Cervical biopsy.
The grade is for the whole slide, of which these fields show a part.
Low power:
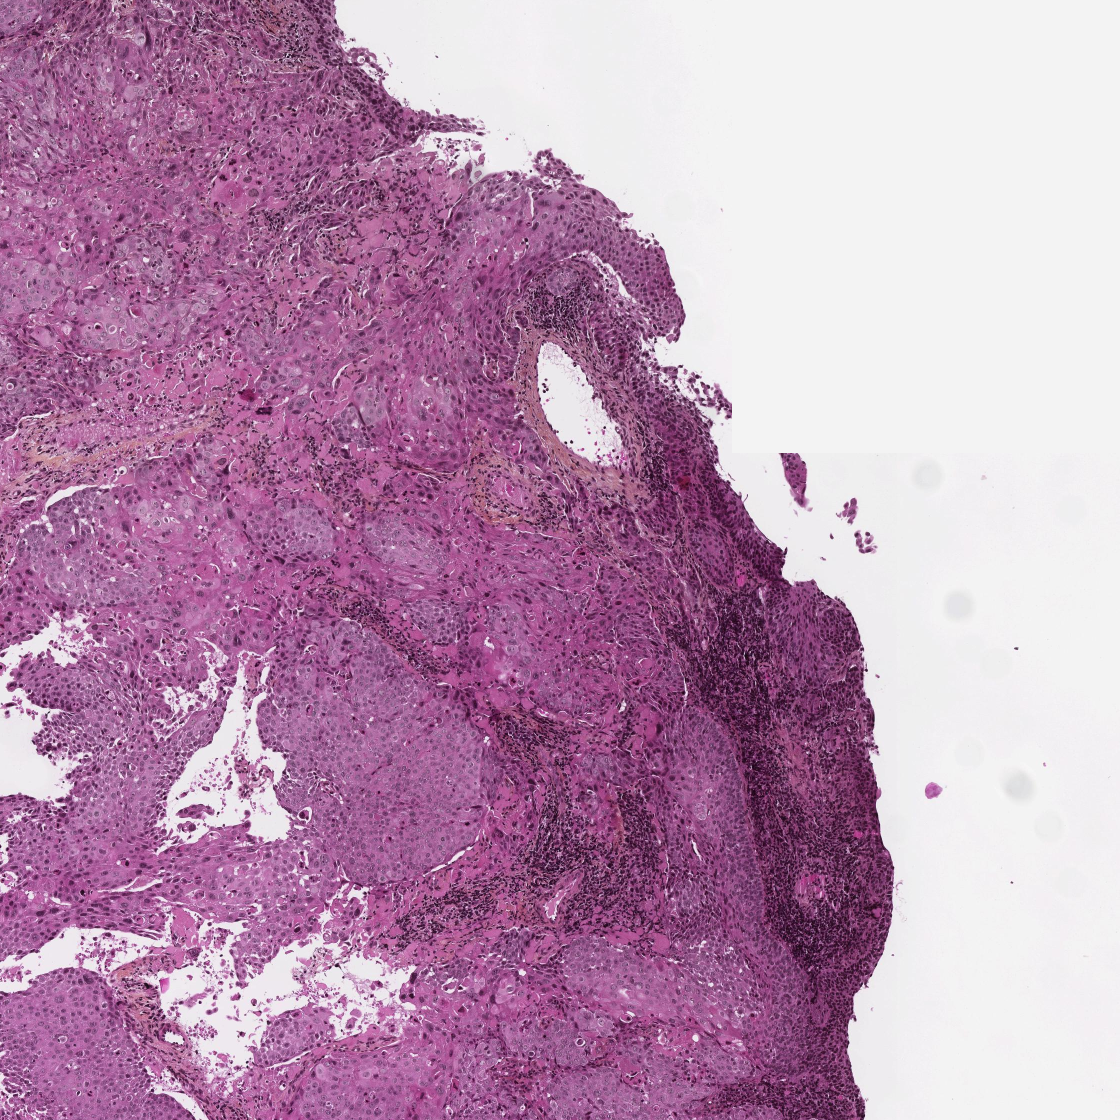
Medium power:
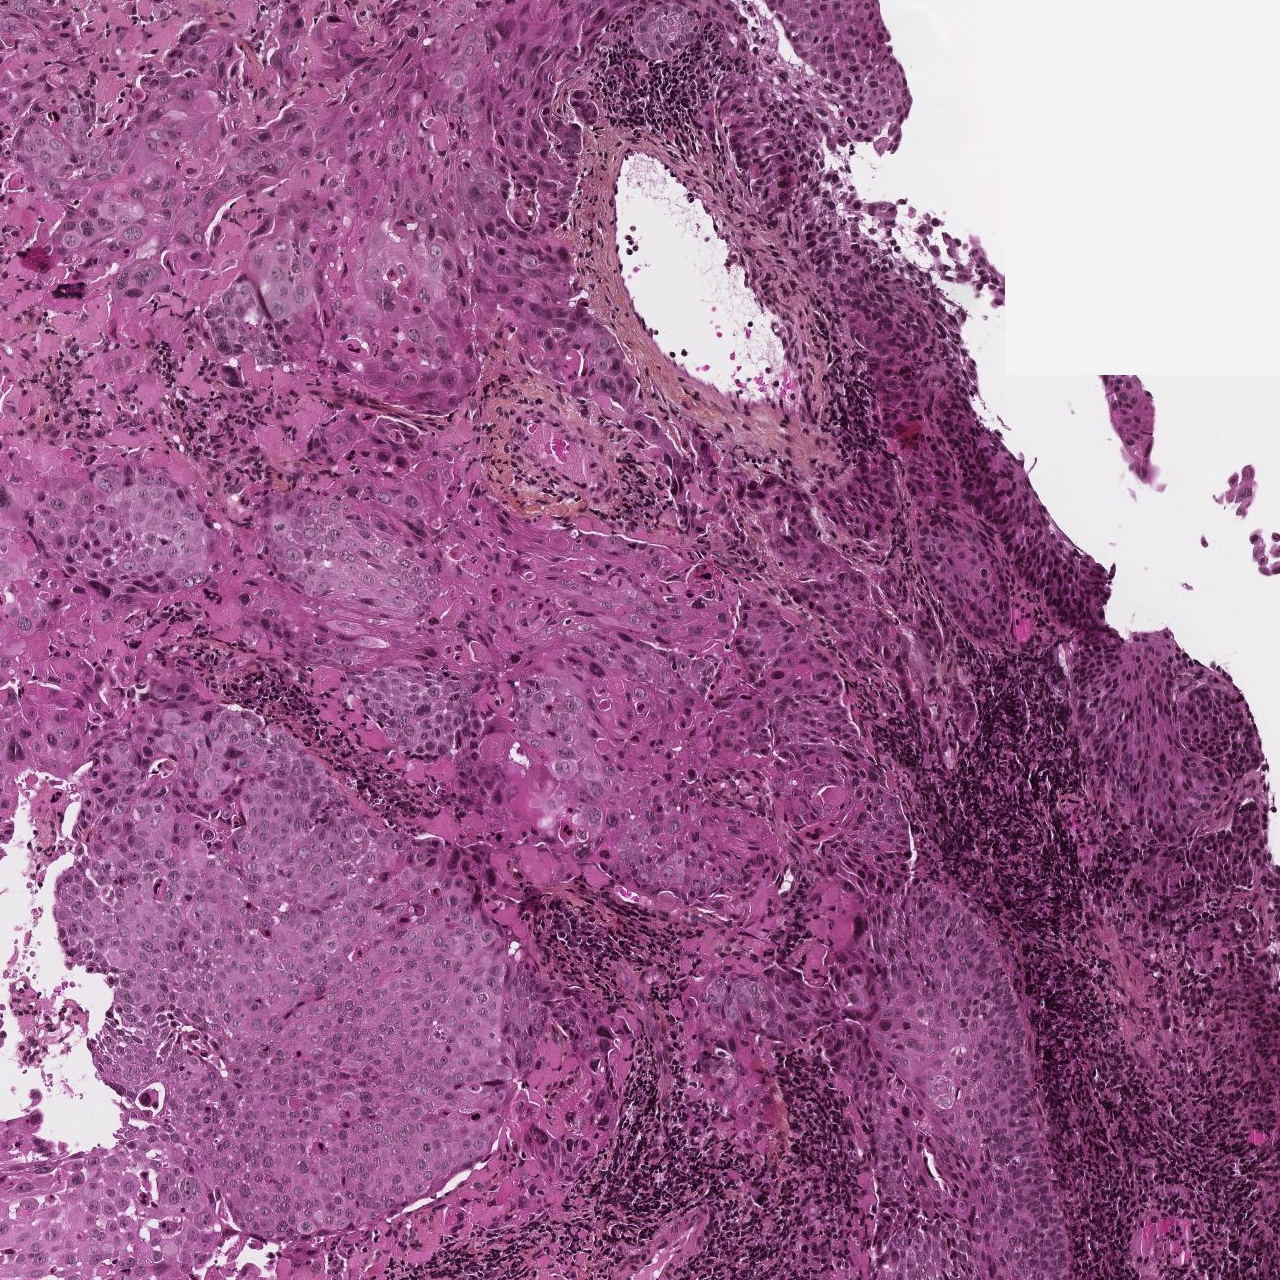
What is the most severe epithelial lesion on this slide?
Invasive cancer (squamous carcinoma).